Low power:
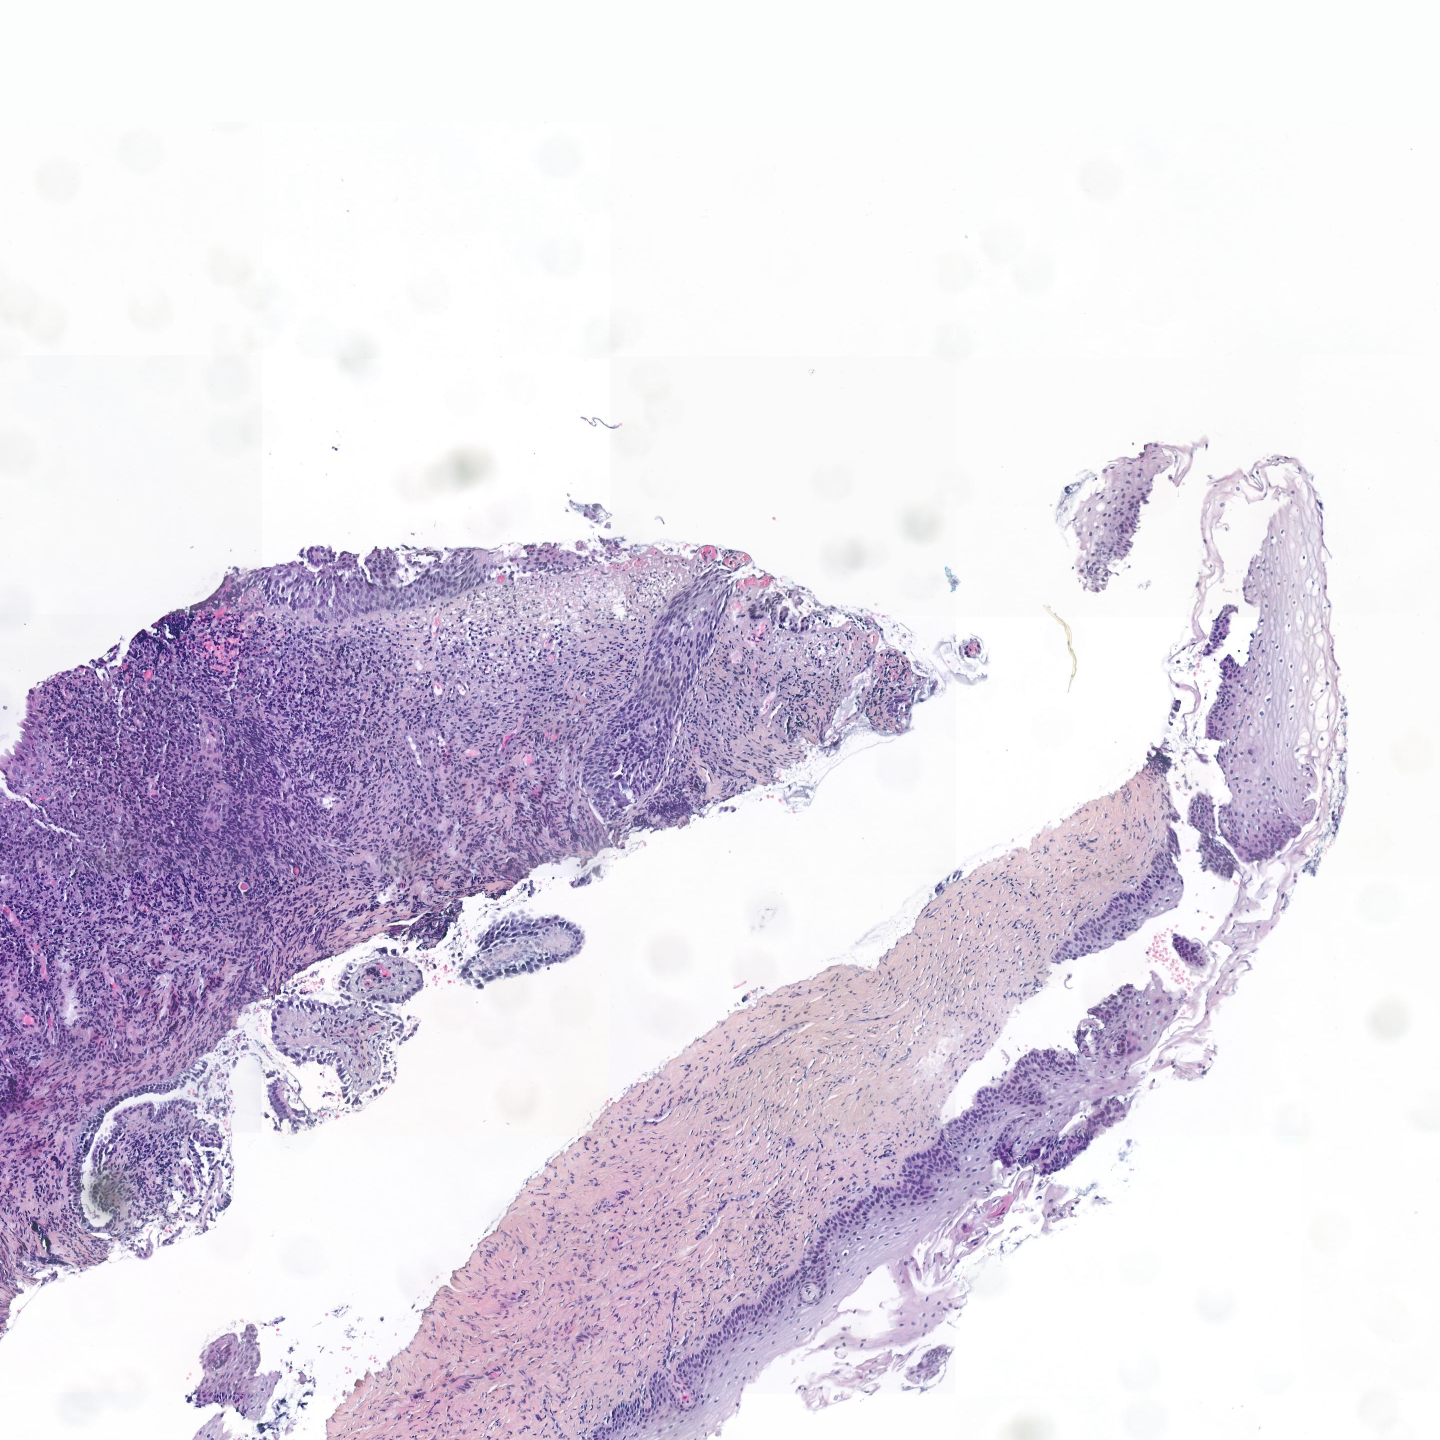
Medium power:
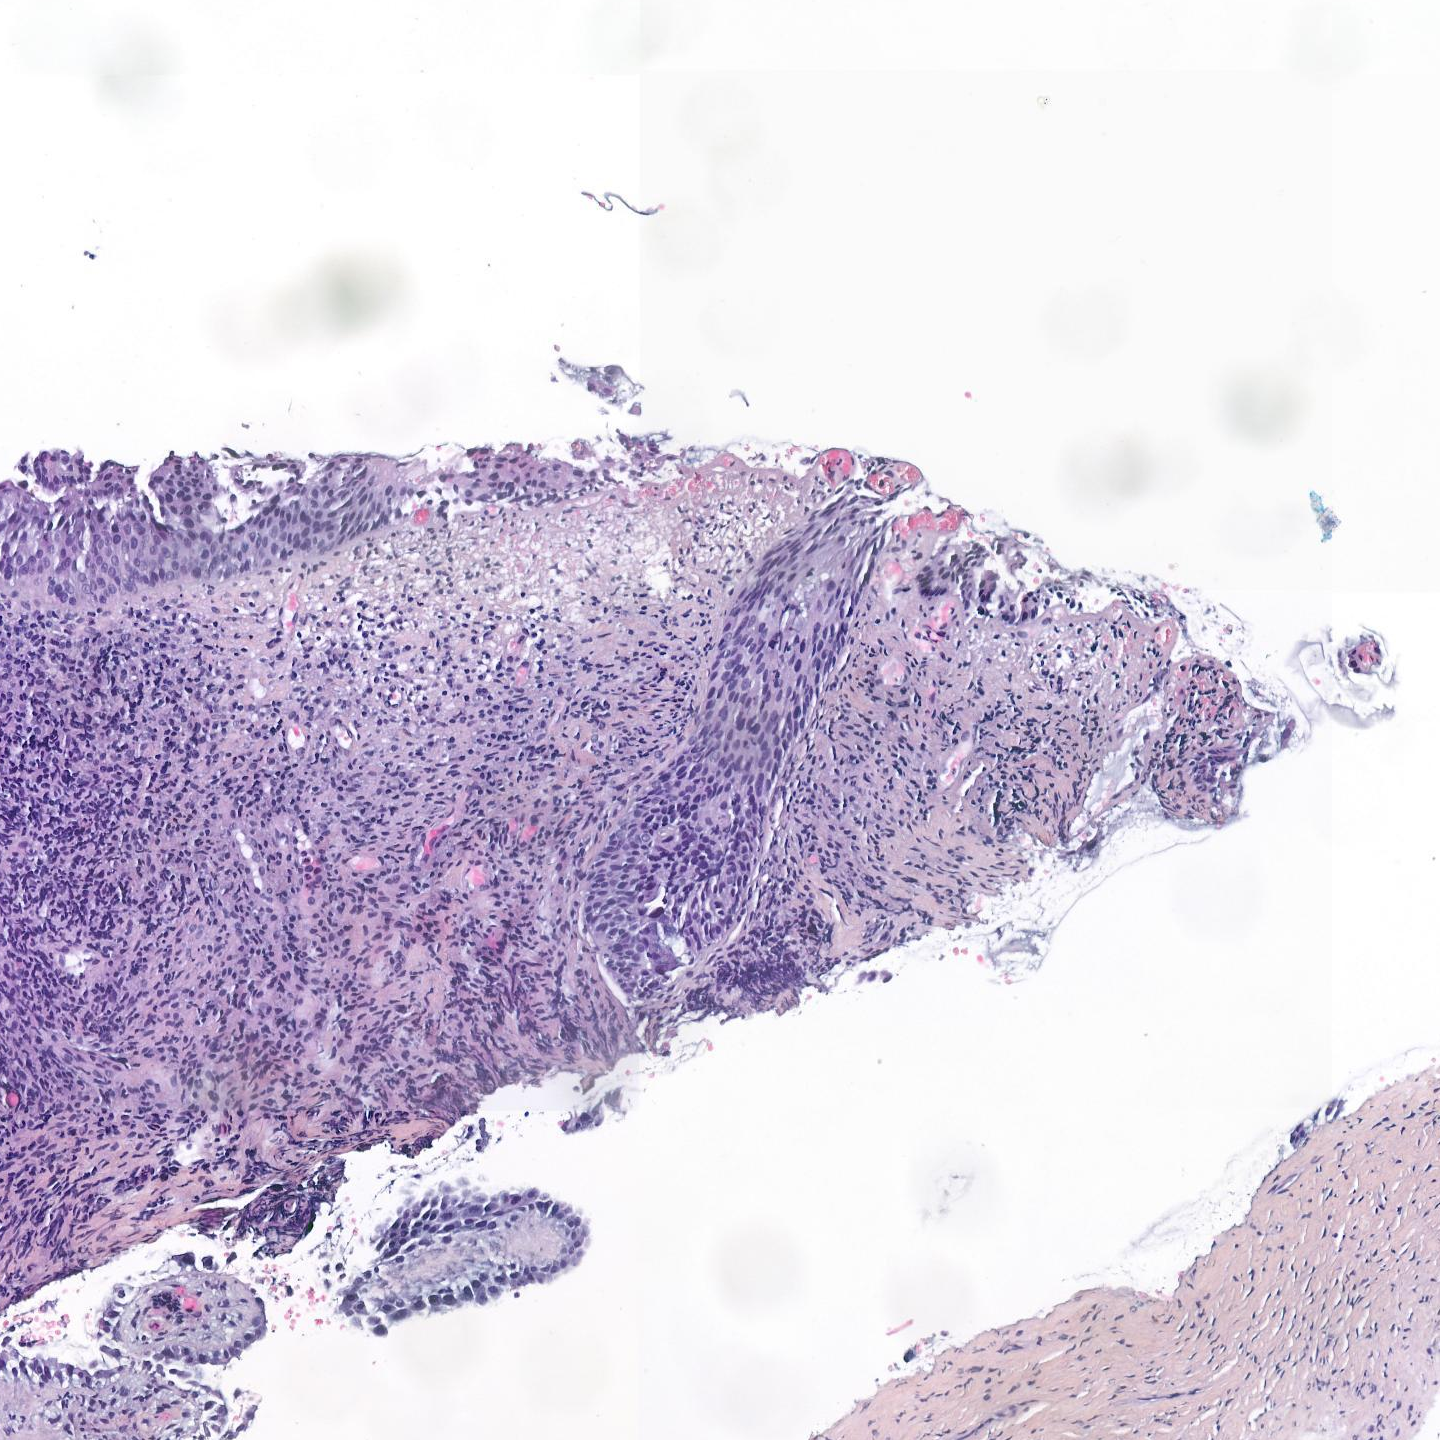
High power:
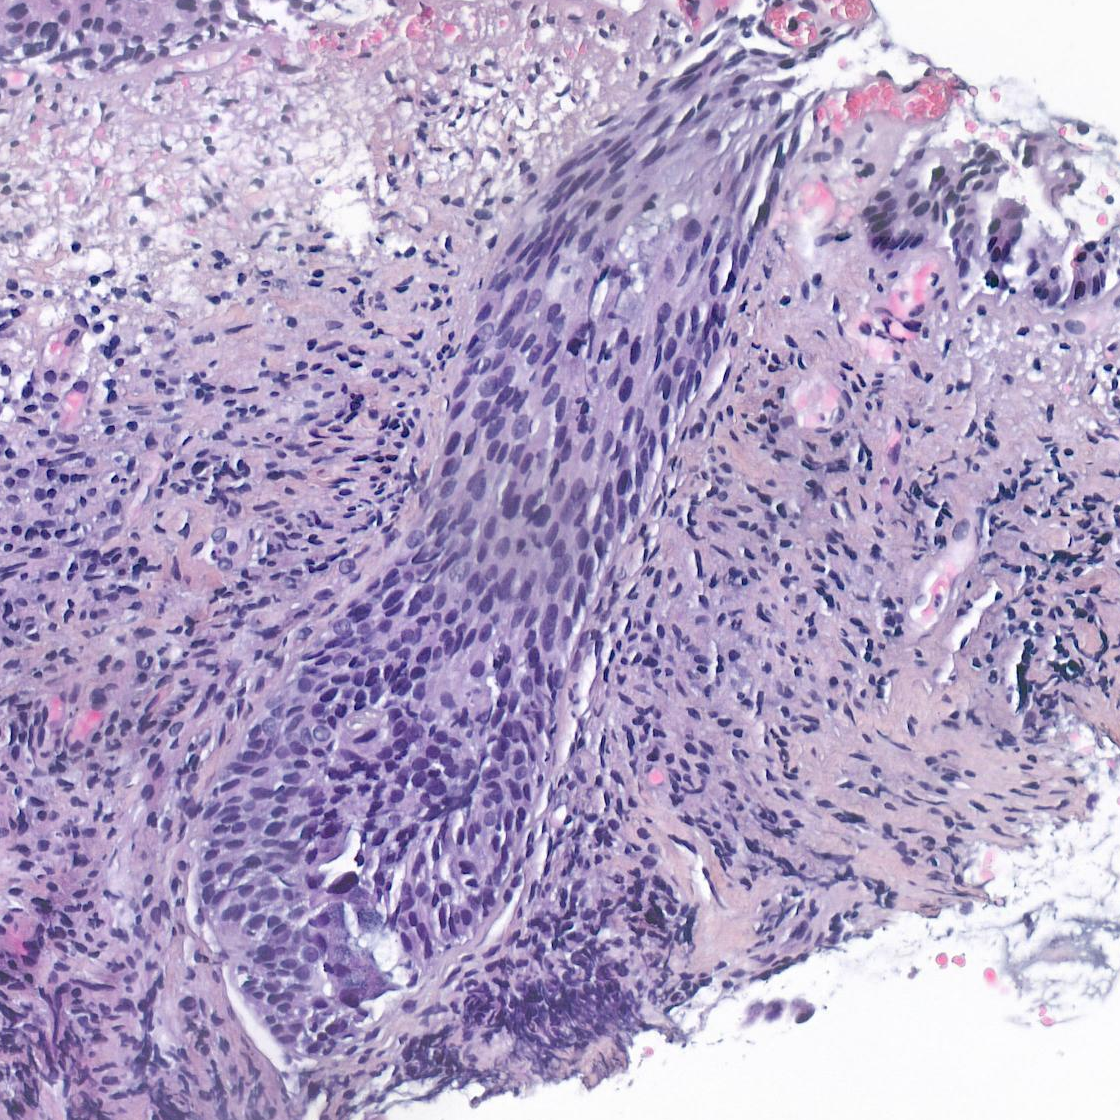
Cervical biopsy.
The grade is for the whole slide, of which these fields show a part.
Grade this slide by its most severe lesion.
Slide grade: HSIL (high-grade squamous intraepithelial lesion).